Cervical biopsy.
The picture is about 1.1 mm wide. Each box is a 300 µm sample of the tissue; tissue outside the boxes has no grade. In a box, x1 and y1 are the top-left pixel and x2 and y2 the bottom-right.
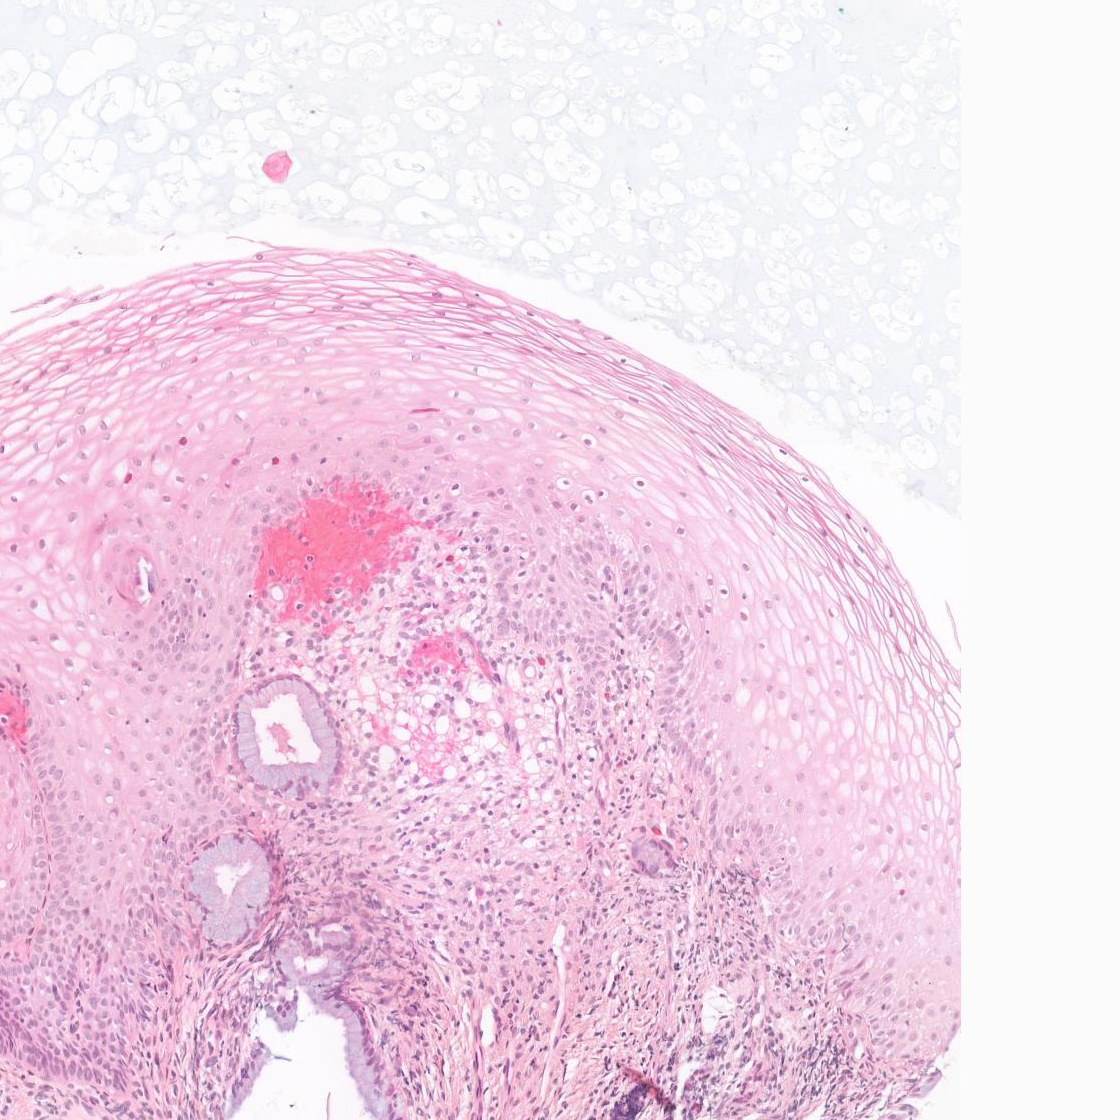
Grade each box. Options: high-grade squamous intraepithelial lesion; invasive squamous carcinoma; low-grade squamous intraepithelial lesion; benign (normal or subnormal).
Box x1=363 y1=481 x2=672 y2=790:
Benign (normal or subnormal).
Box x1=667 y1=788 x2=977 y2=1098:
Benign (normal or subnormal).
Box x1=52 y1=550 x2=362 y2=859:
Benign (normal or subnormal).